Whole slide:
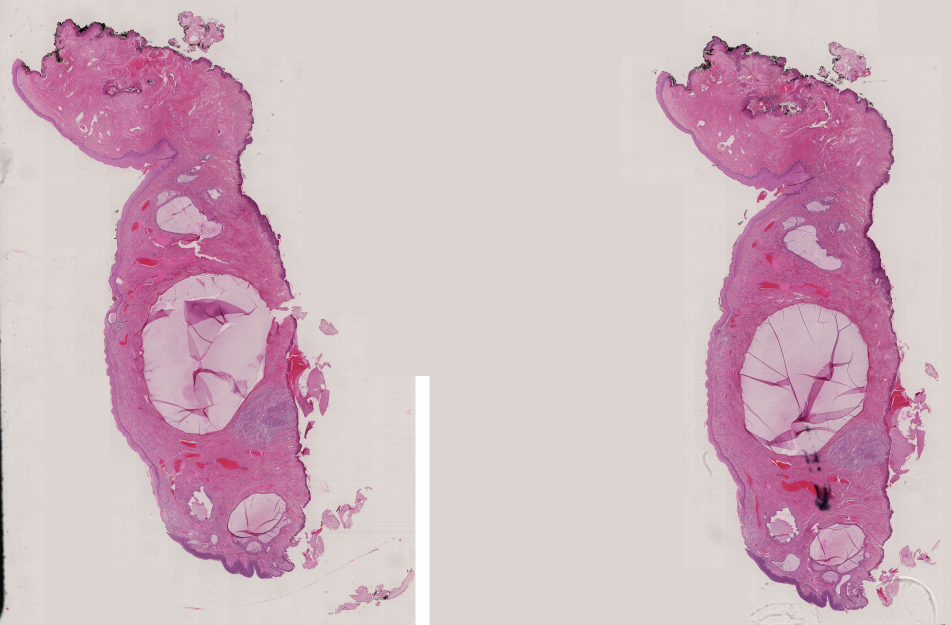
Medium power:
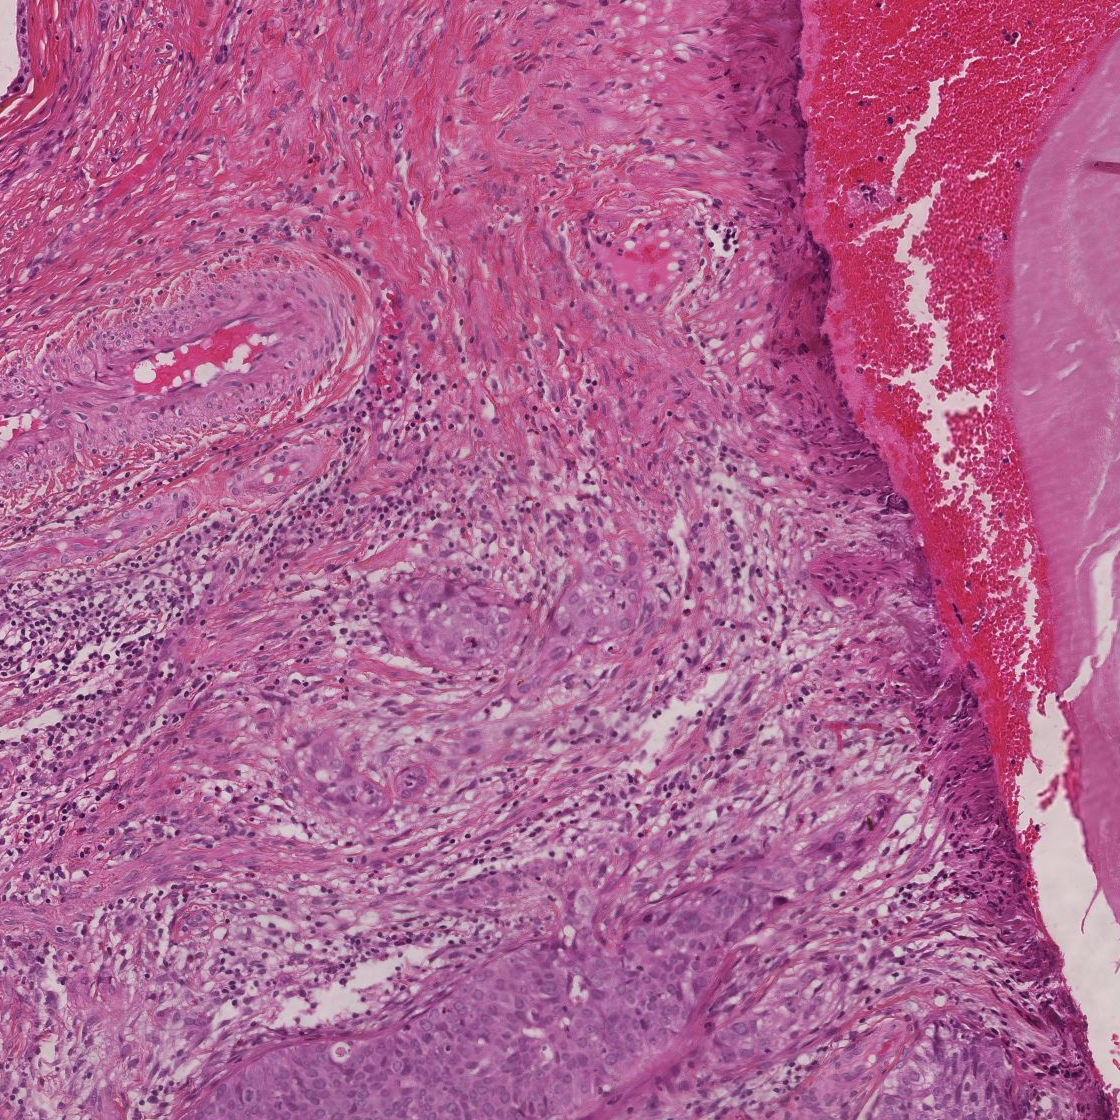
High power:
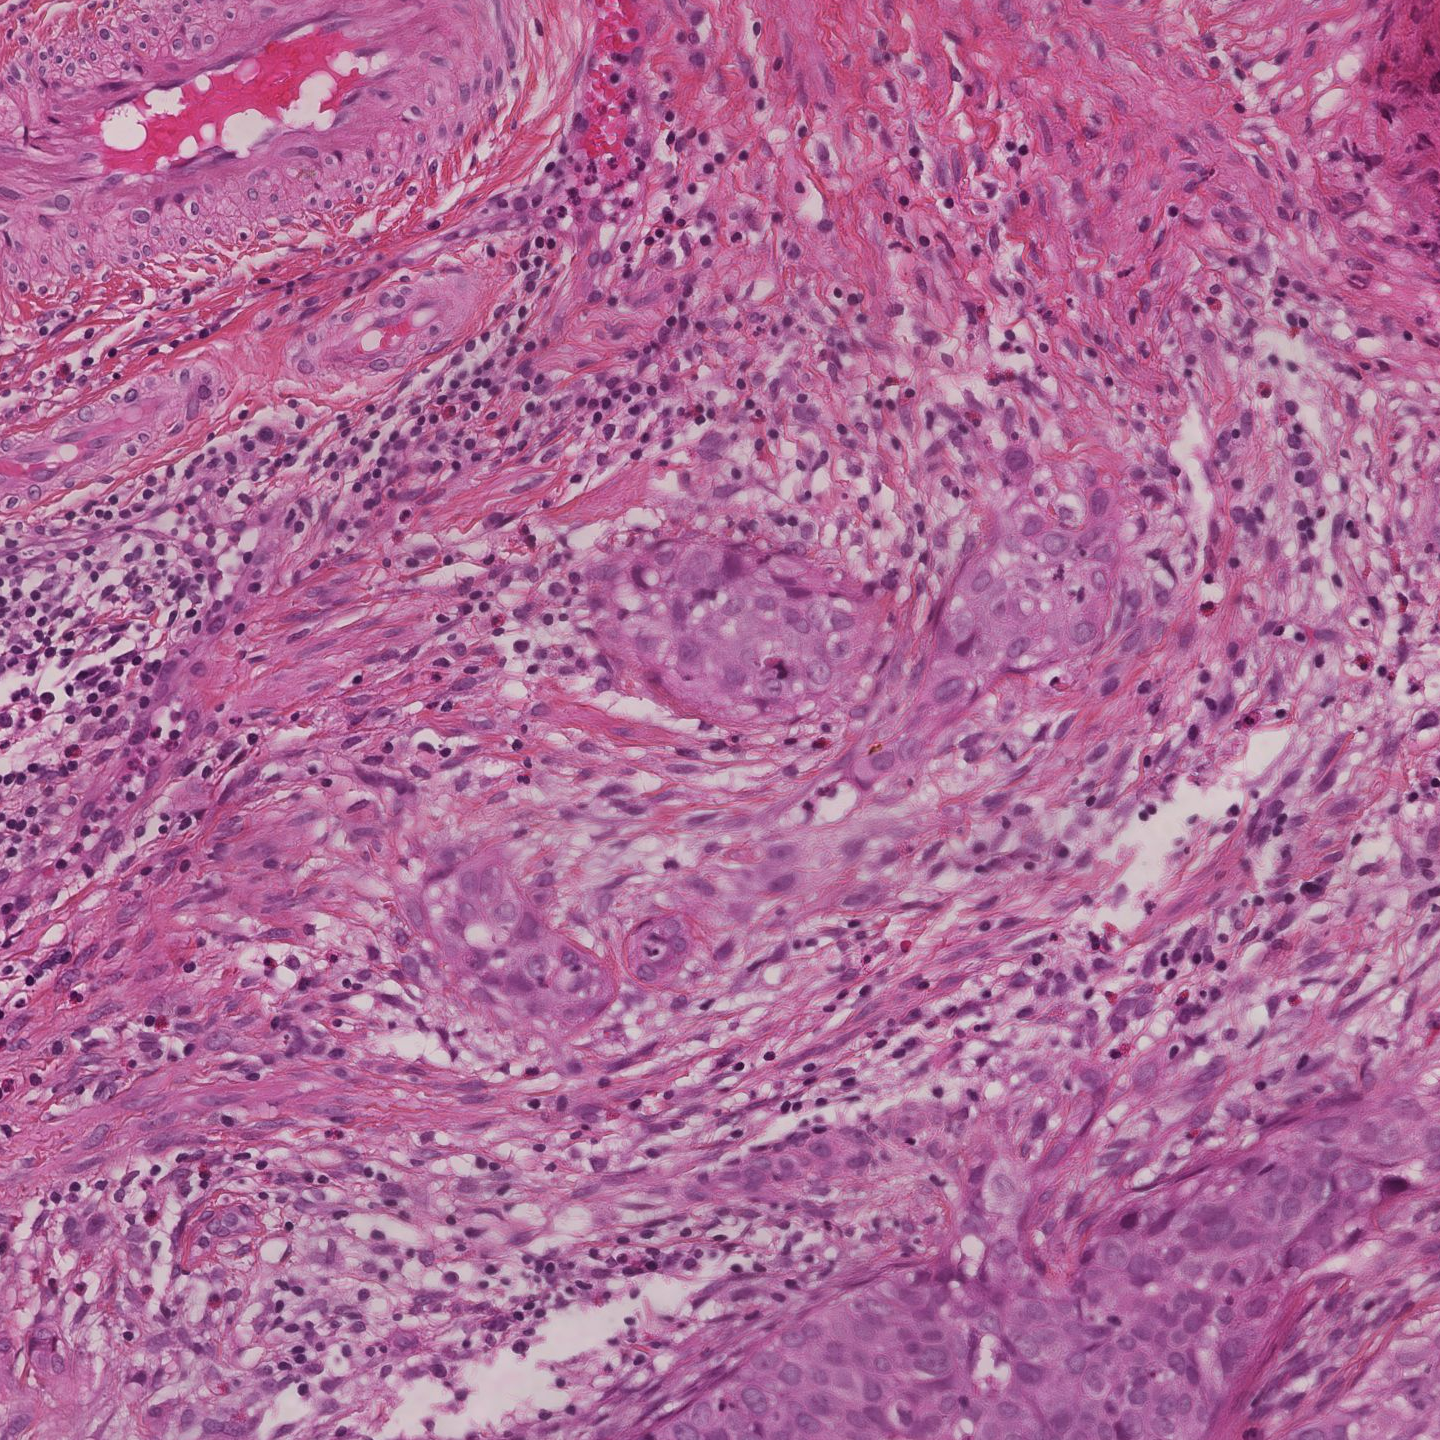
Cervical conization.
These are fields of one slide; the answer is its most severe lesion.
Invasive cancer (squamous carcinoma).